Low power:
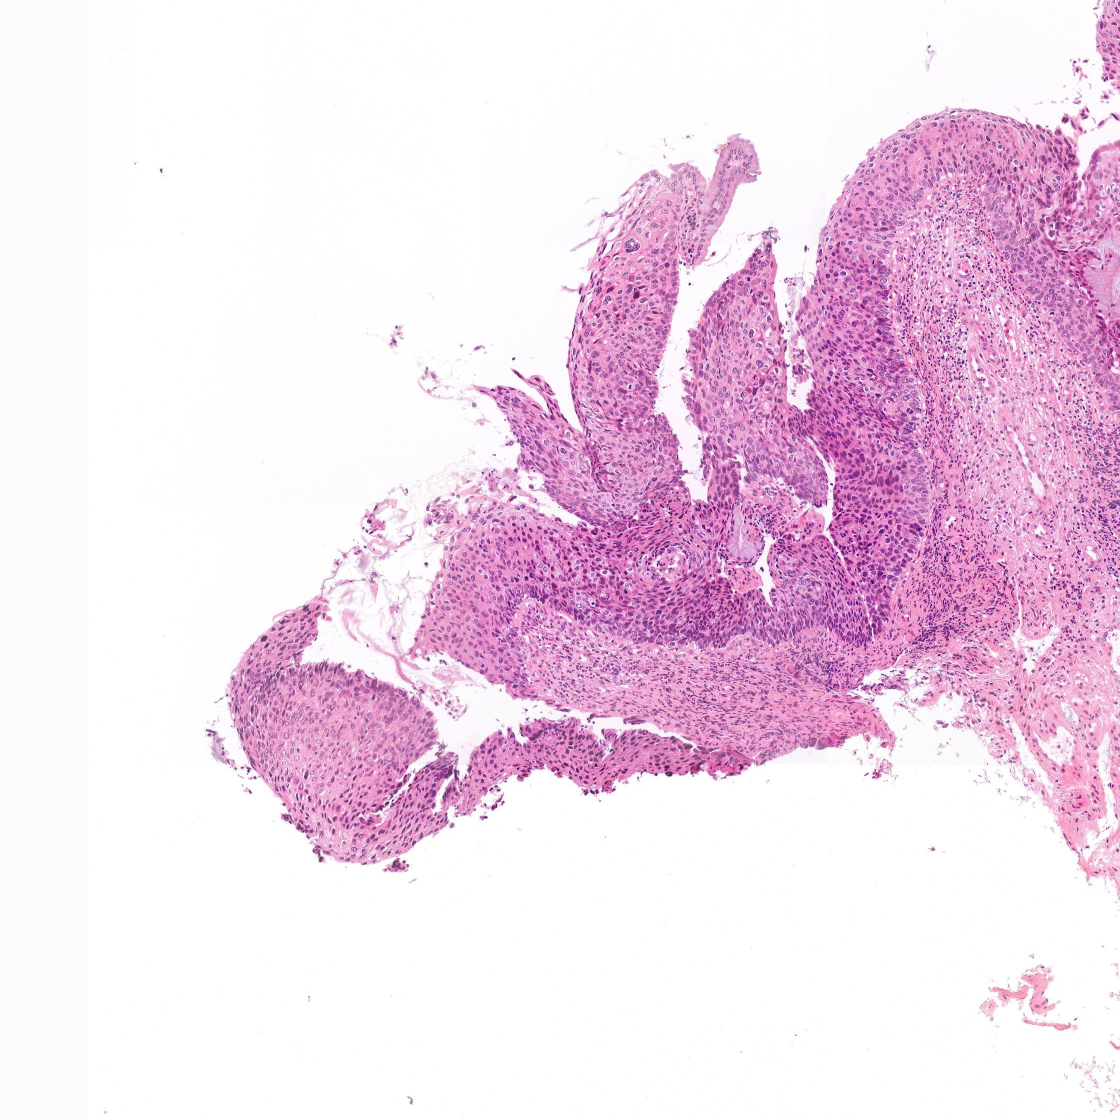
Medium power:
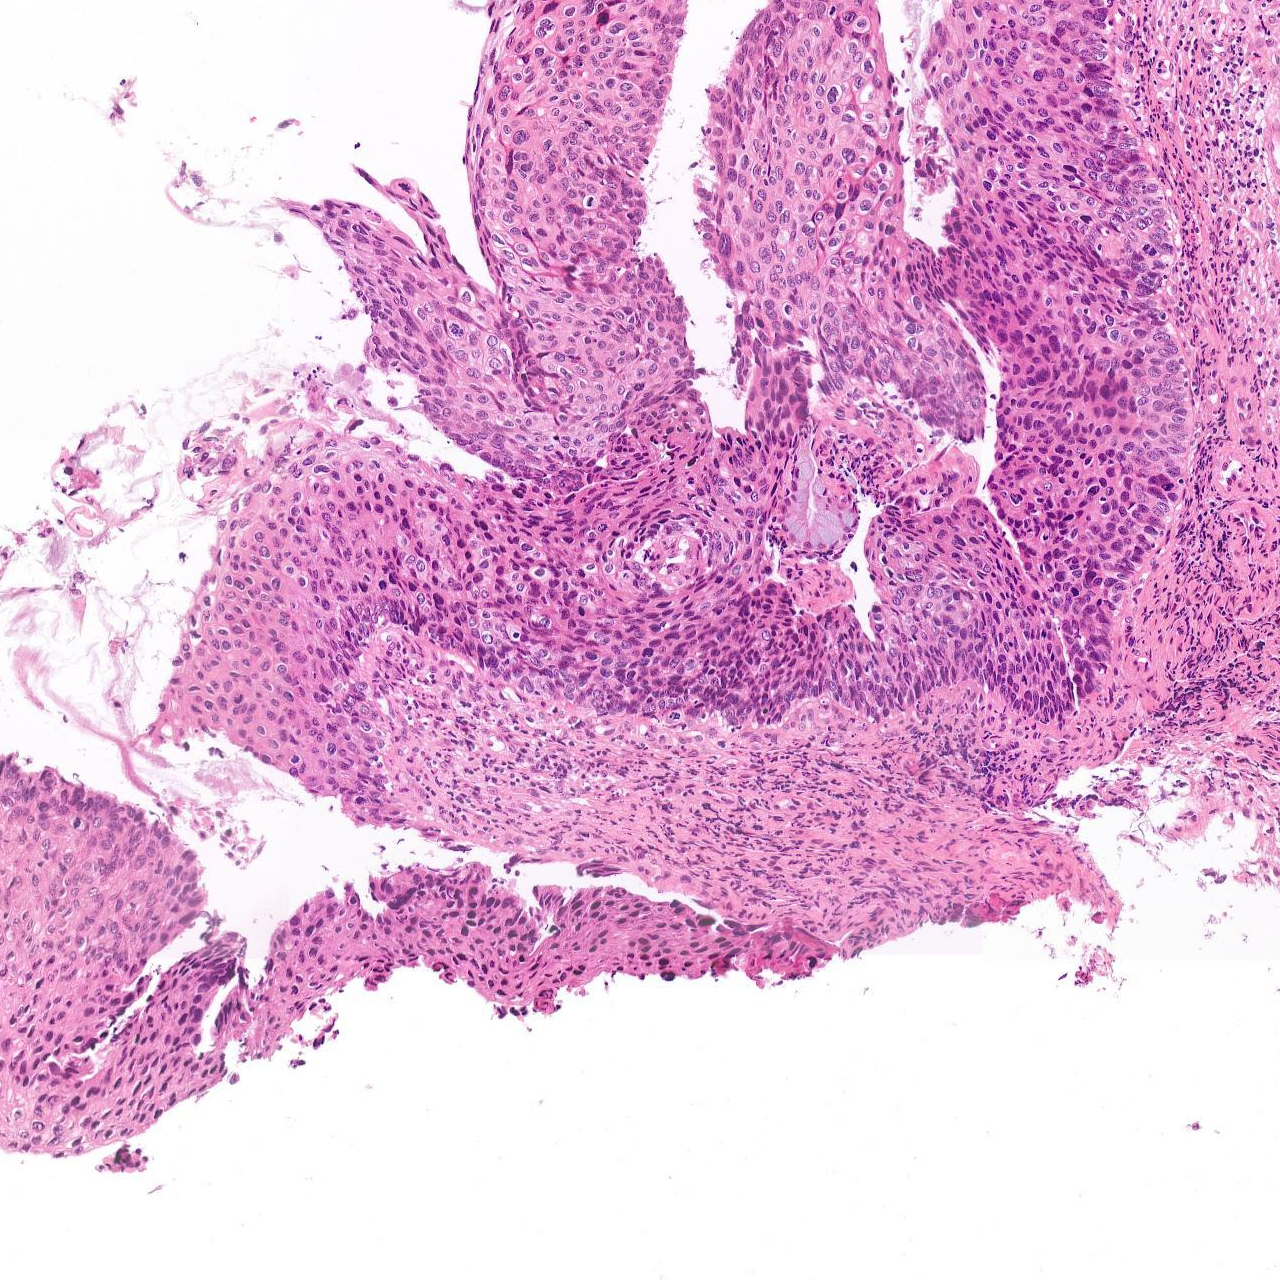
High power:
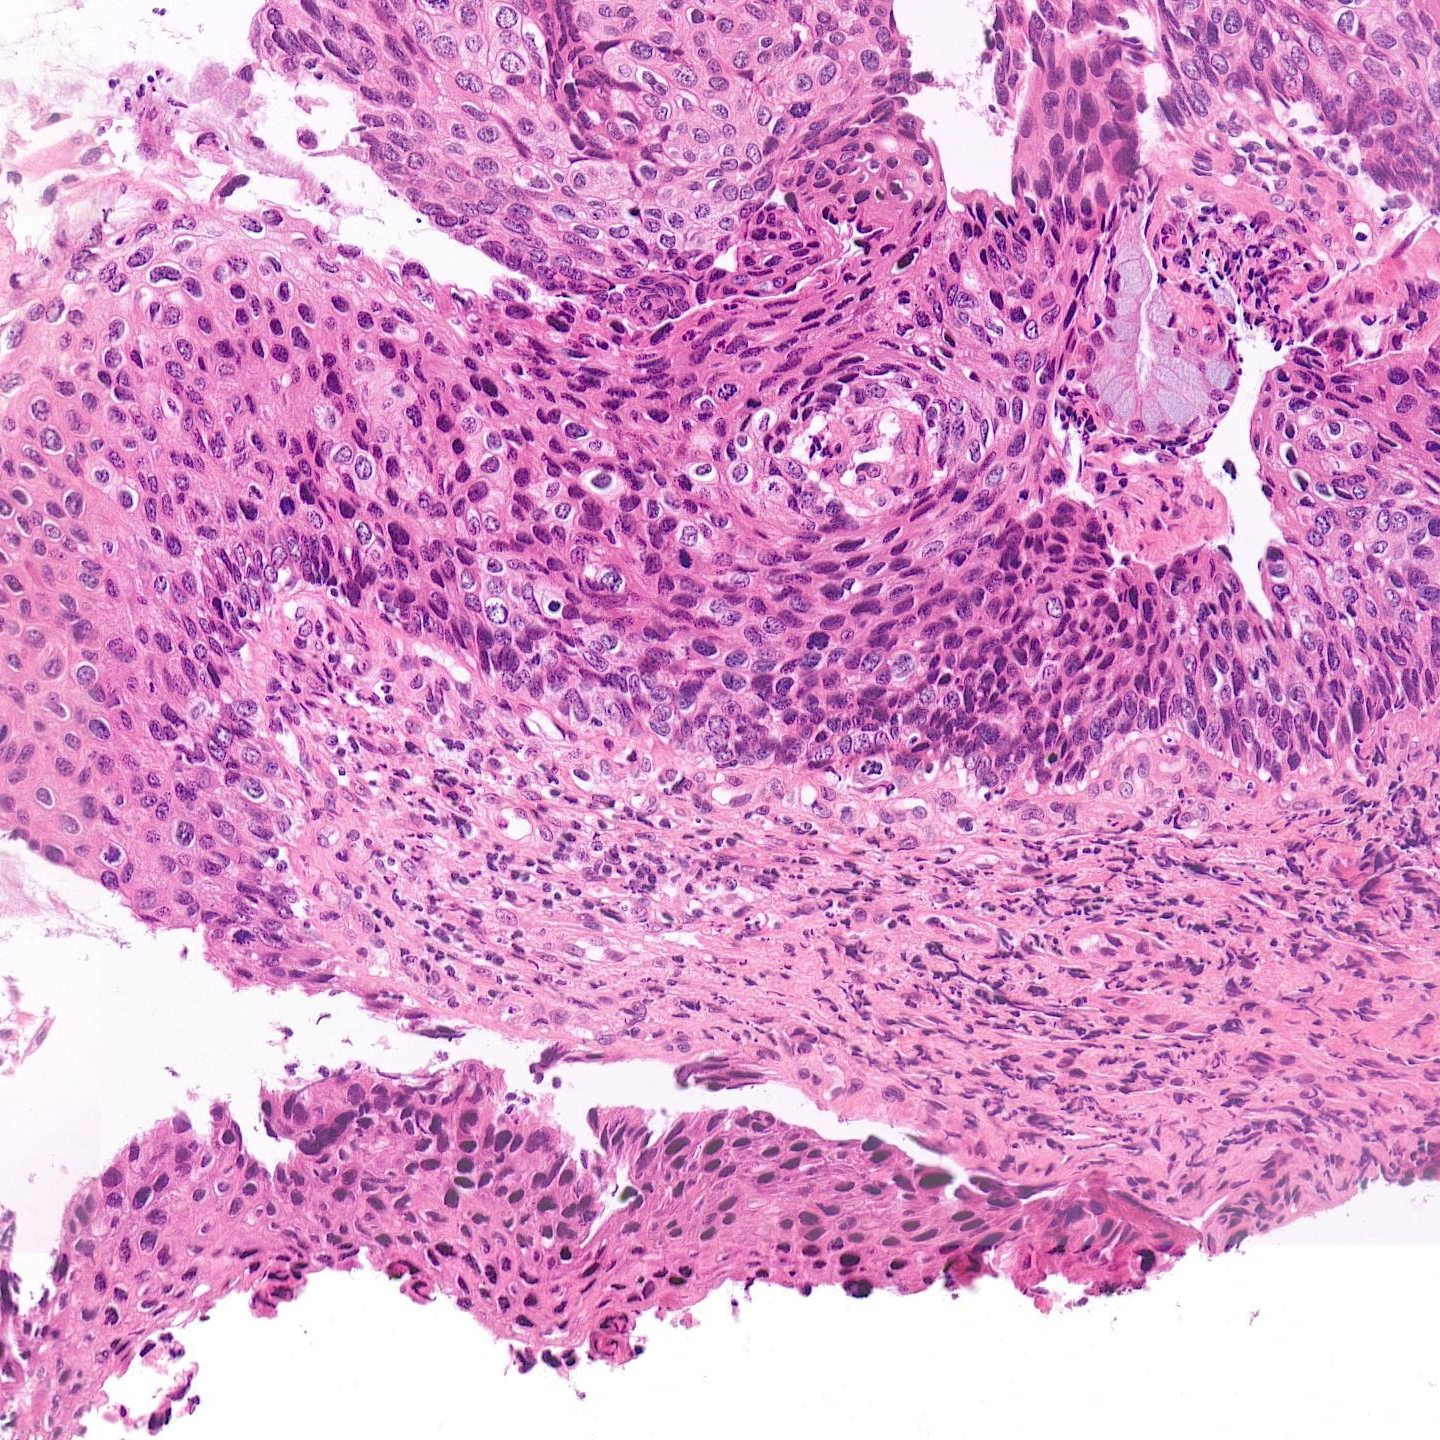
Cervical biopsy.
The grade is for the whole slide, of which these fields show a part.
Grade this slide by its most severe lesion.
HSIL (high-grade squamous intraepithelial lesion).